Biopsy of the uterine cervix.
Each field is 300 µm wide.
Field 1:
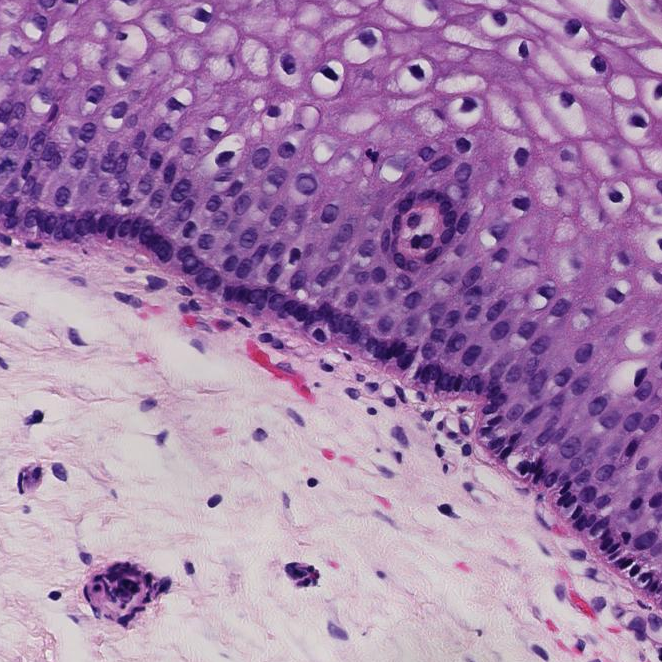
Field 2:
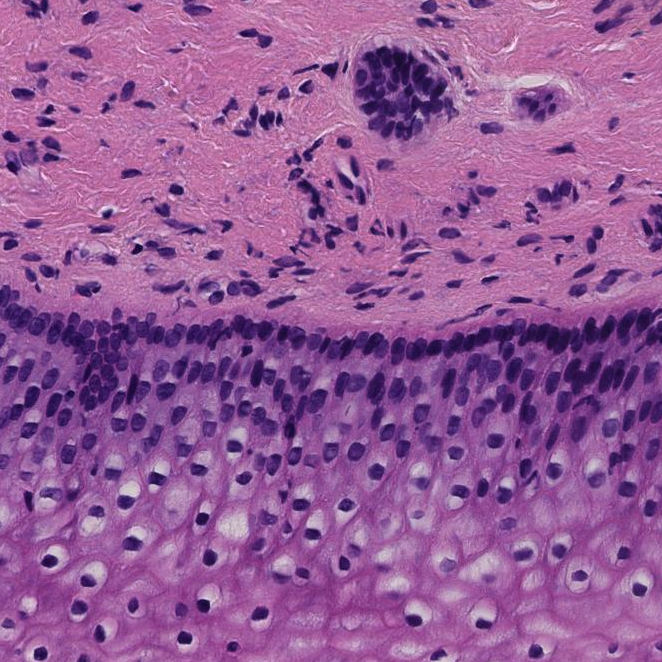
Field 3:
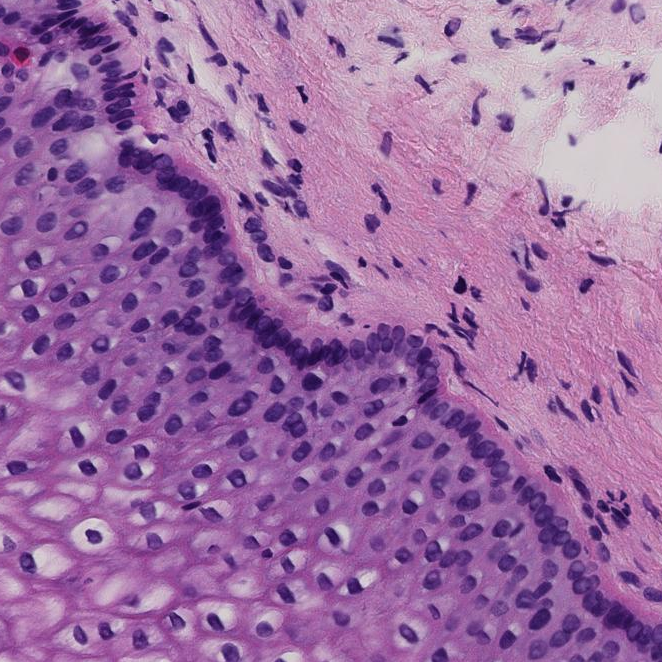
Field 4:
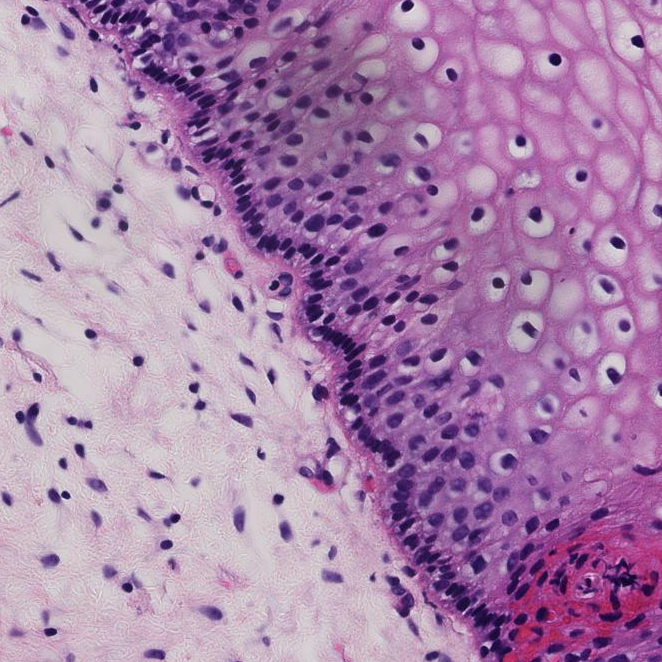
Field 1: benign (normal or subnormal).
Field 2: benign (normal or subnormal).
Field 3: benign (normal or subnormal).
Field 4: benign (normal or subnormal).